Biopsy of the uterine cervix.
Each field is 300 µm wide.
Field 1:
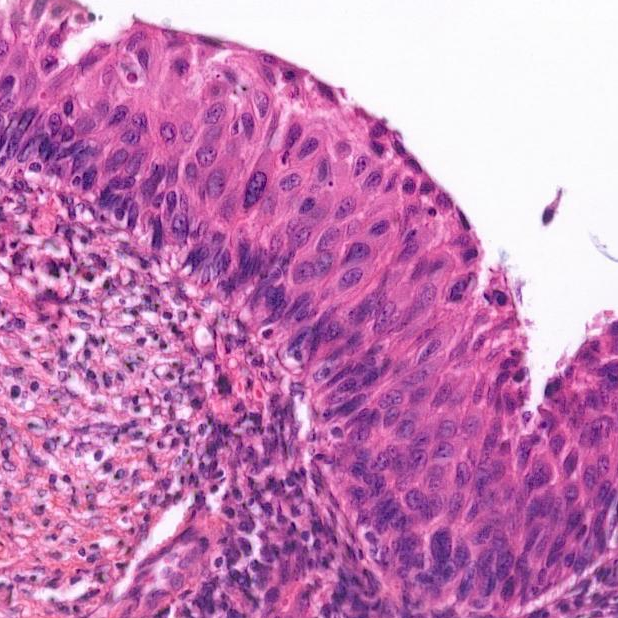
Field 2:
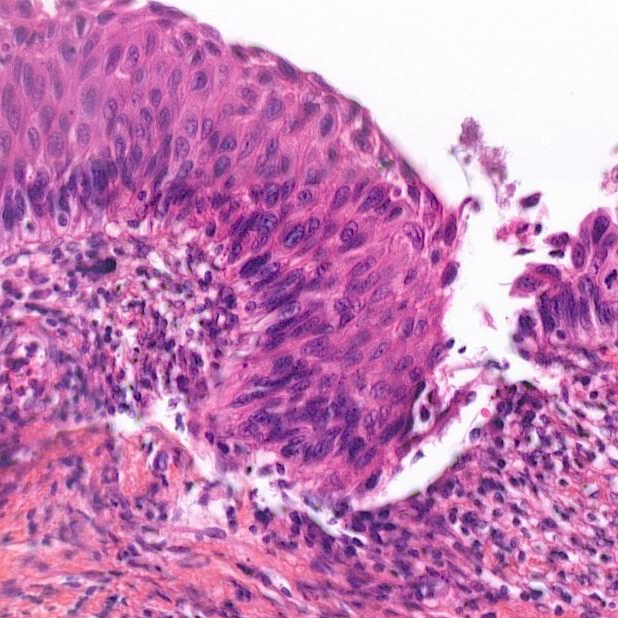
Field 1: high-grade squamous intraepithelial lesion.
Field 2: high-grade squamous intraepithelial lesion.